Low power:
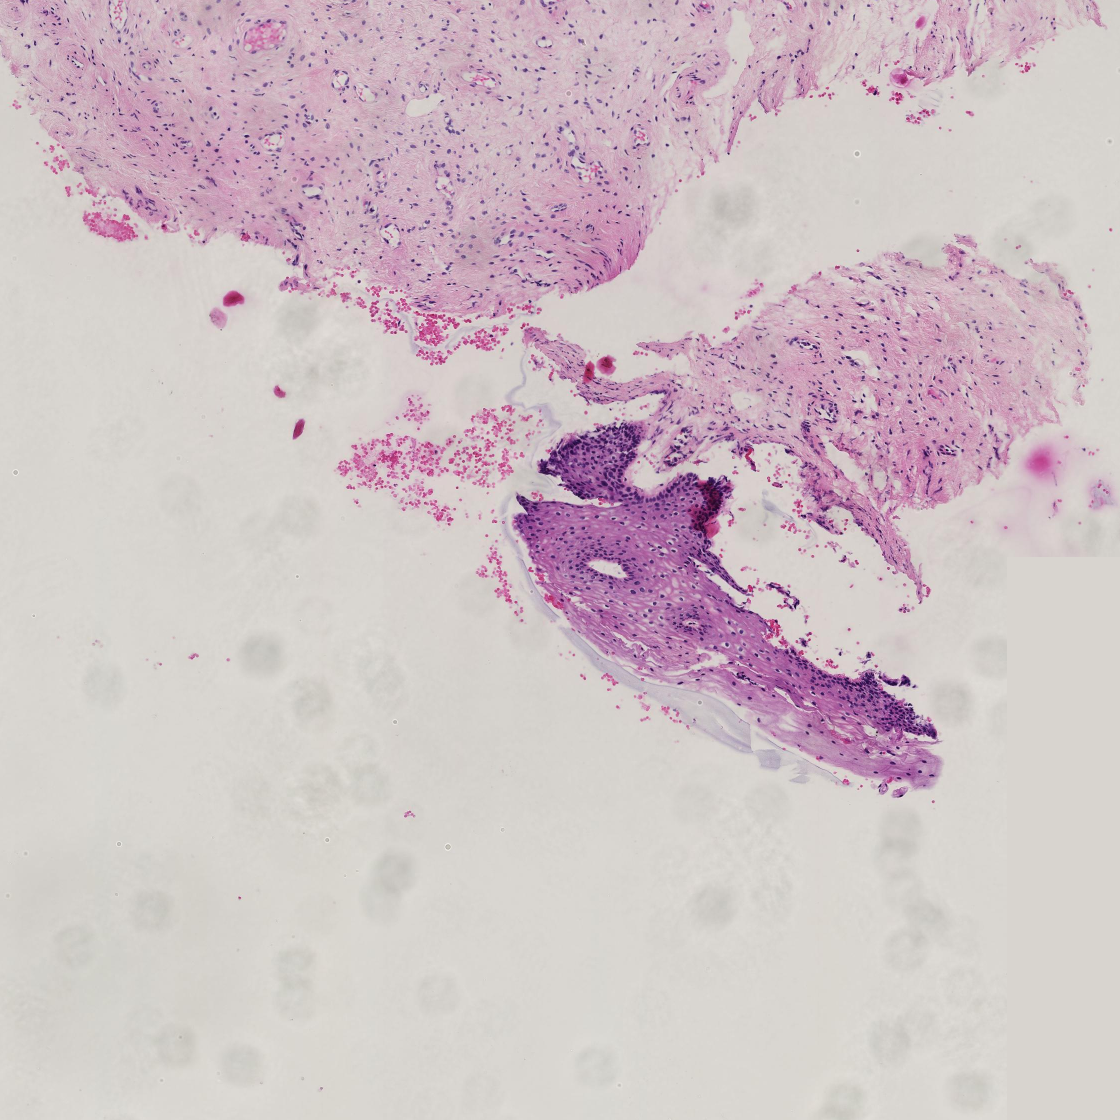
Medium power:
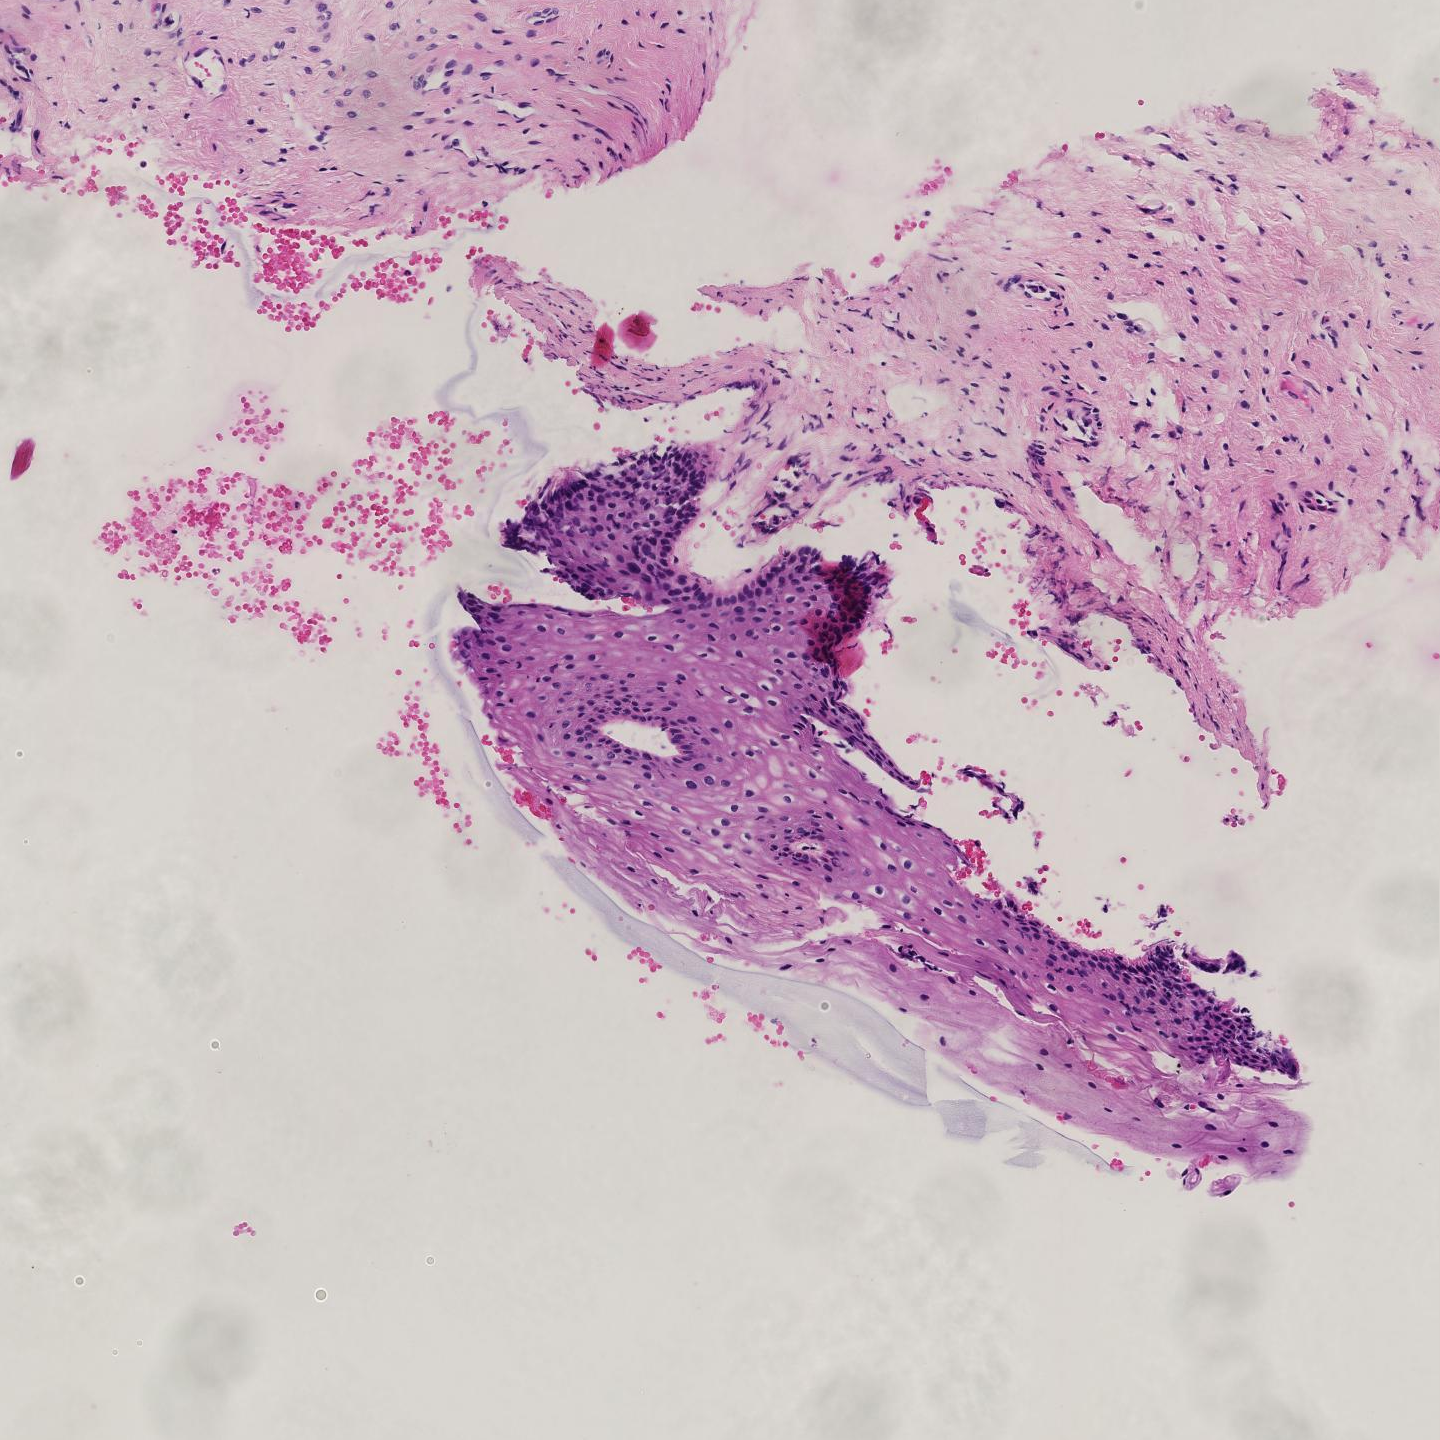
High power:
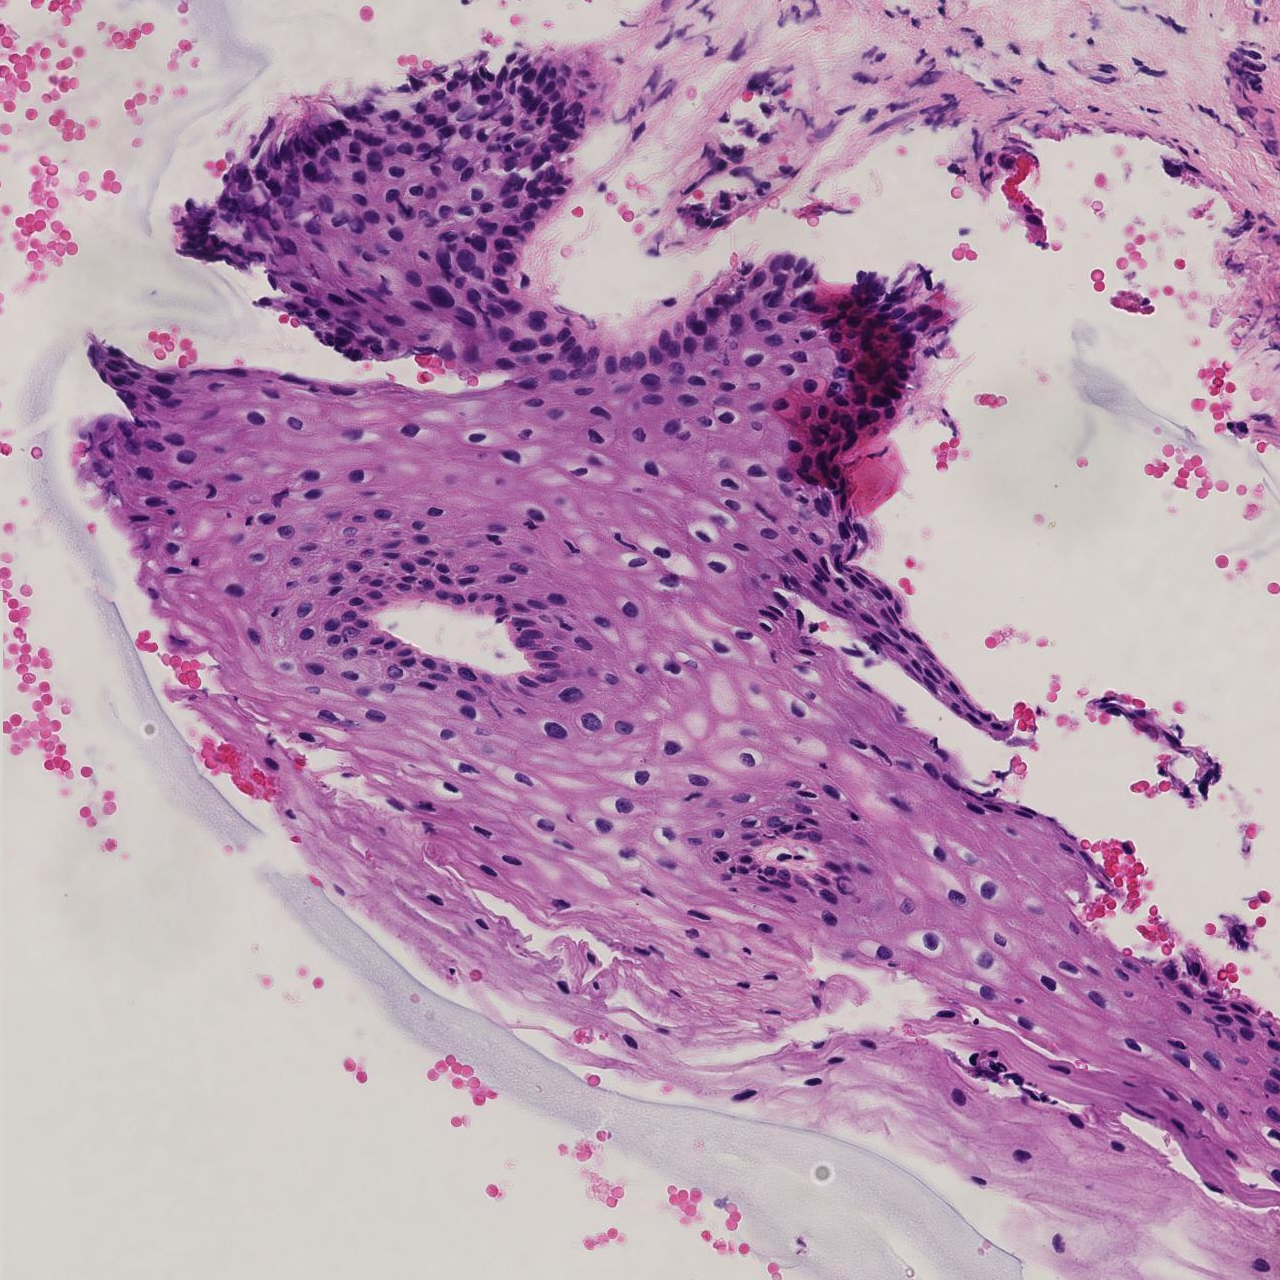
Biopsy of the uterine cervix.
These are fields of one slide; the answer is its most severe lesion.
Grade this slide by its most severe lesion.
Slide grade: benign.